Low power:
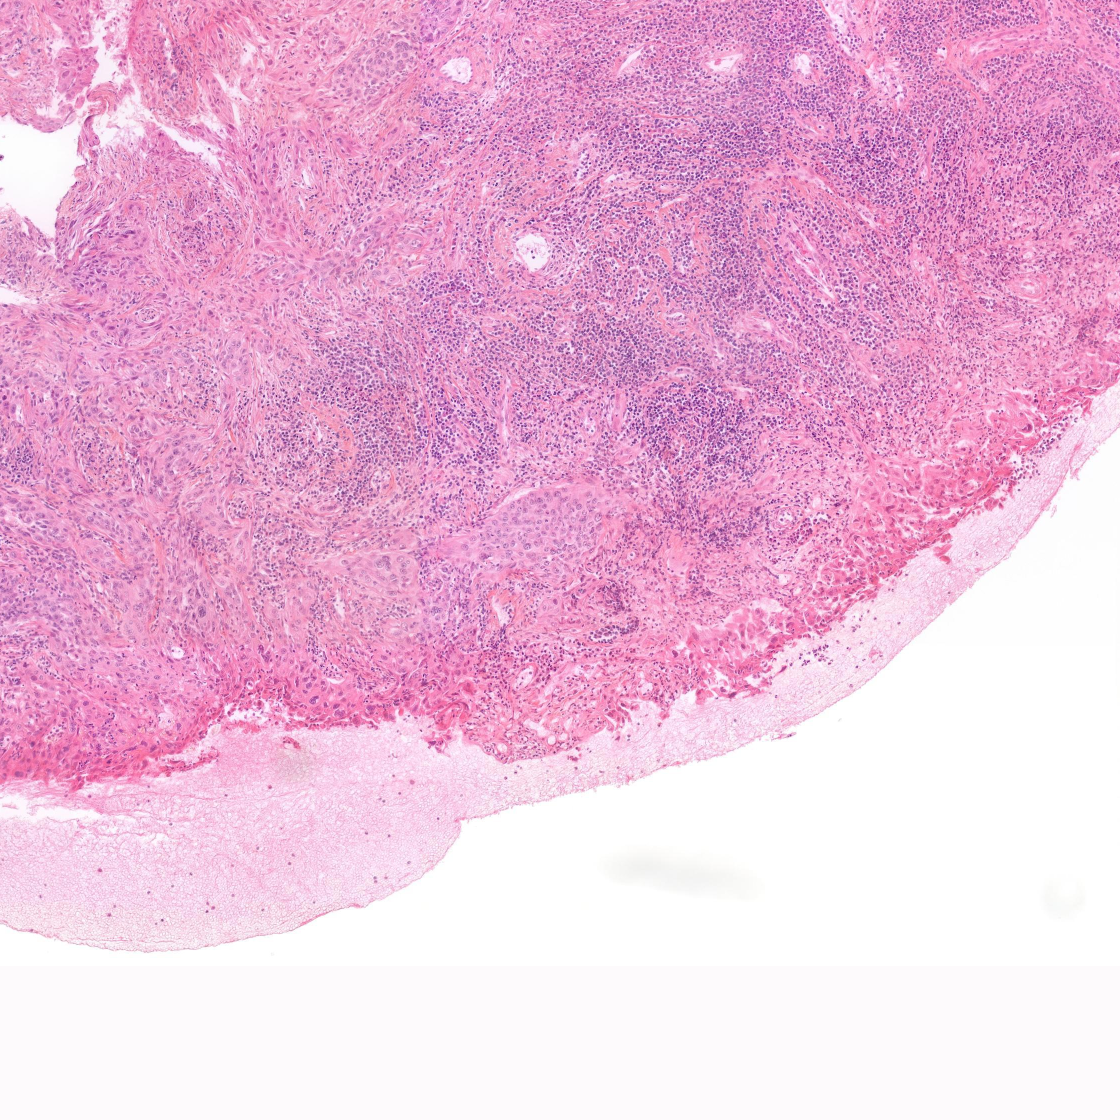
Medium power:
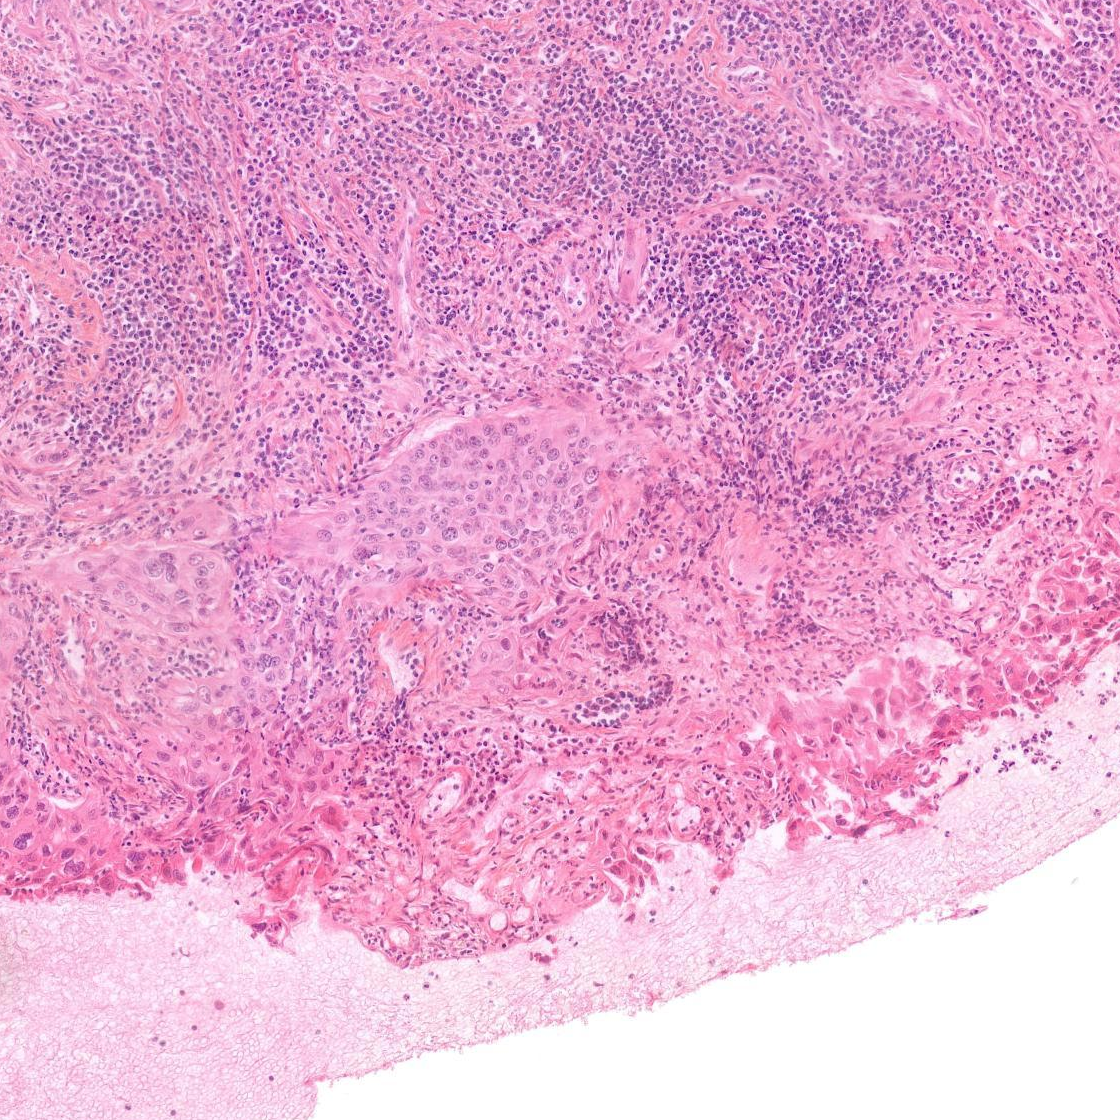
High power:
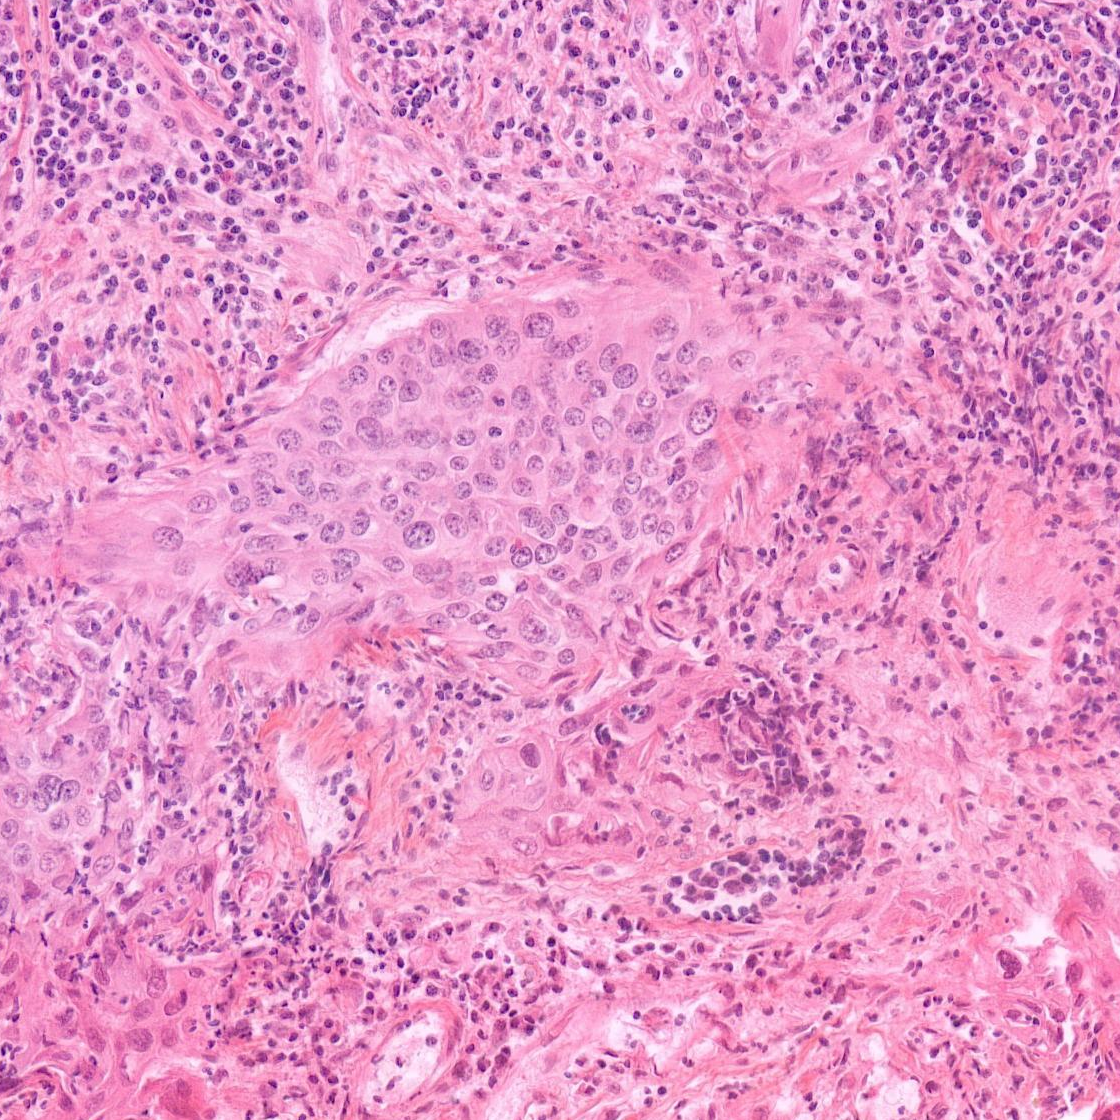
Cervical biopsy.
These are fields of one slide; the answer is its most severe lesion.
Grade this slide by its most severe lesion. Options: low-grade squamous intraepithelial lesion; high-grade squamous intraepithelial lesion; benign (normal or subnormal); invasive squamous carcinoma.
Invasive squamous carcinoma.